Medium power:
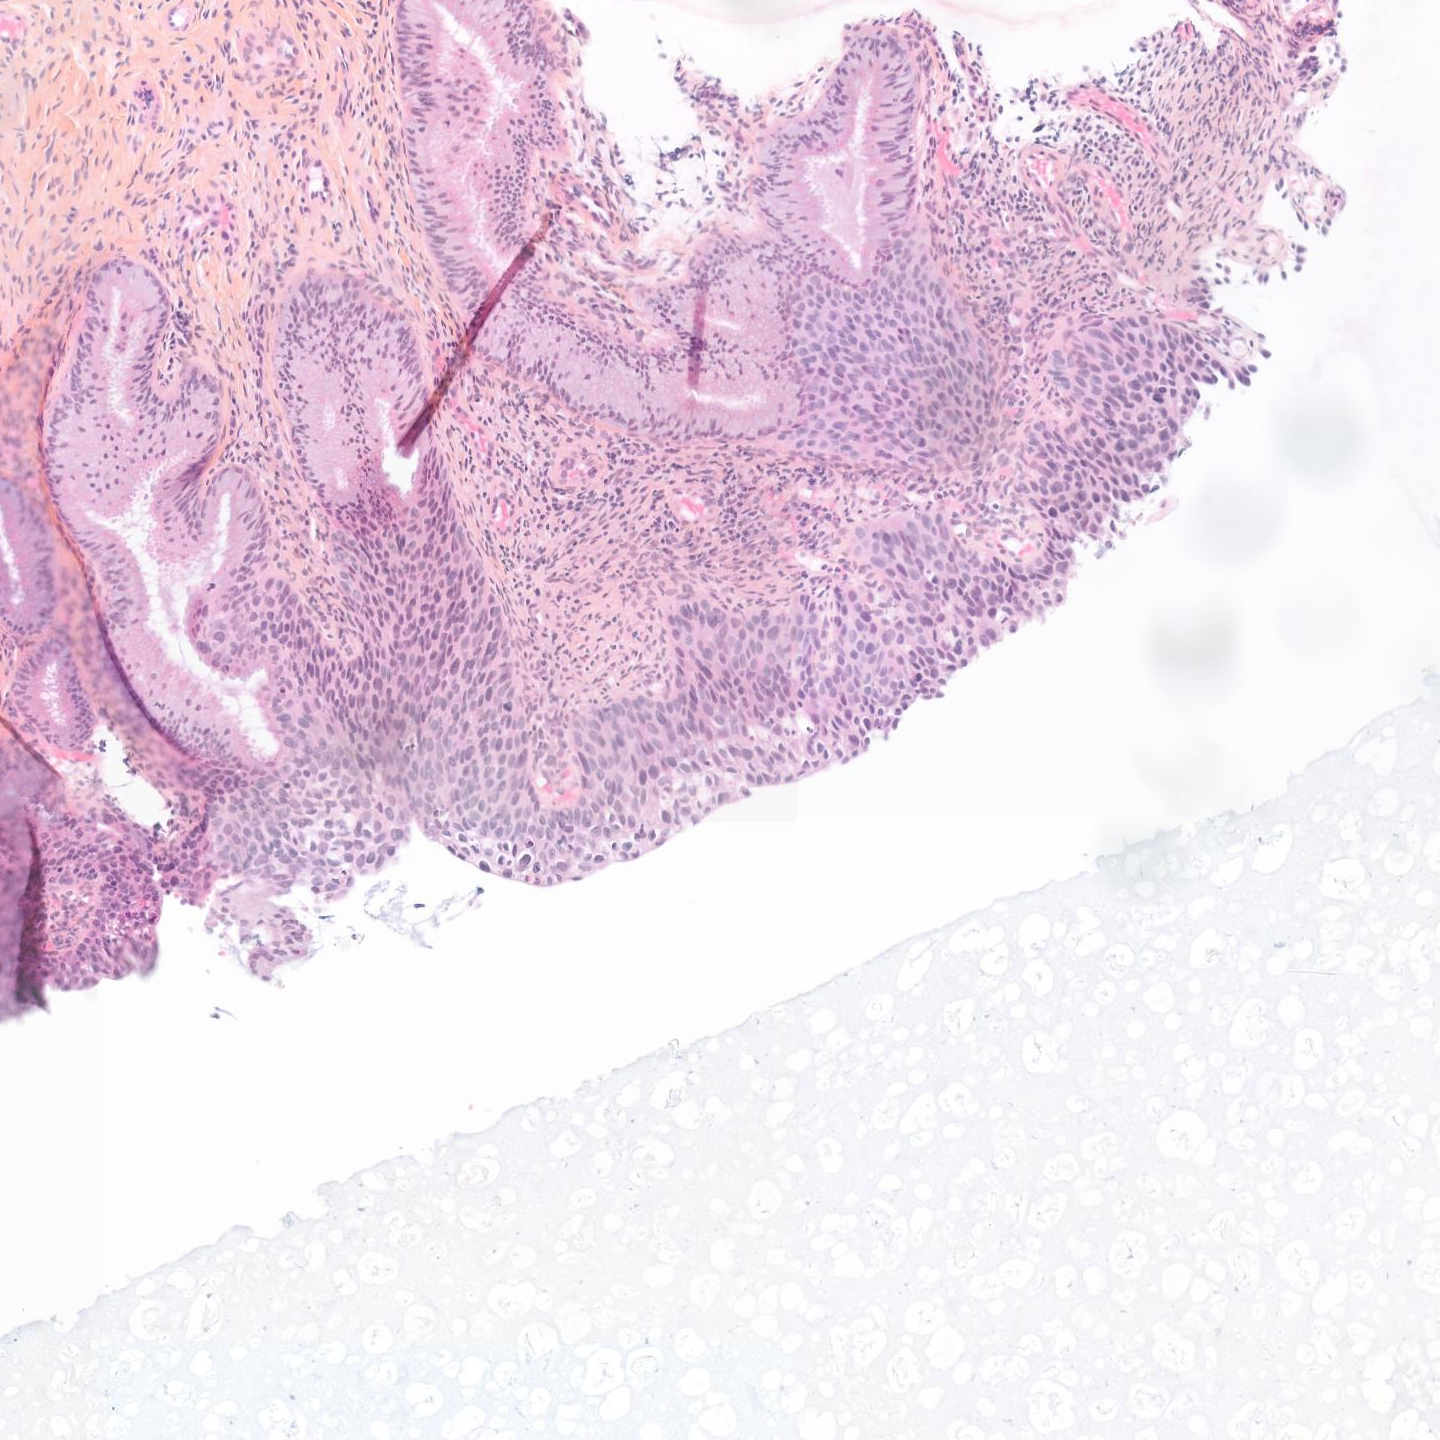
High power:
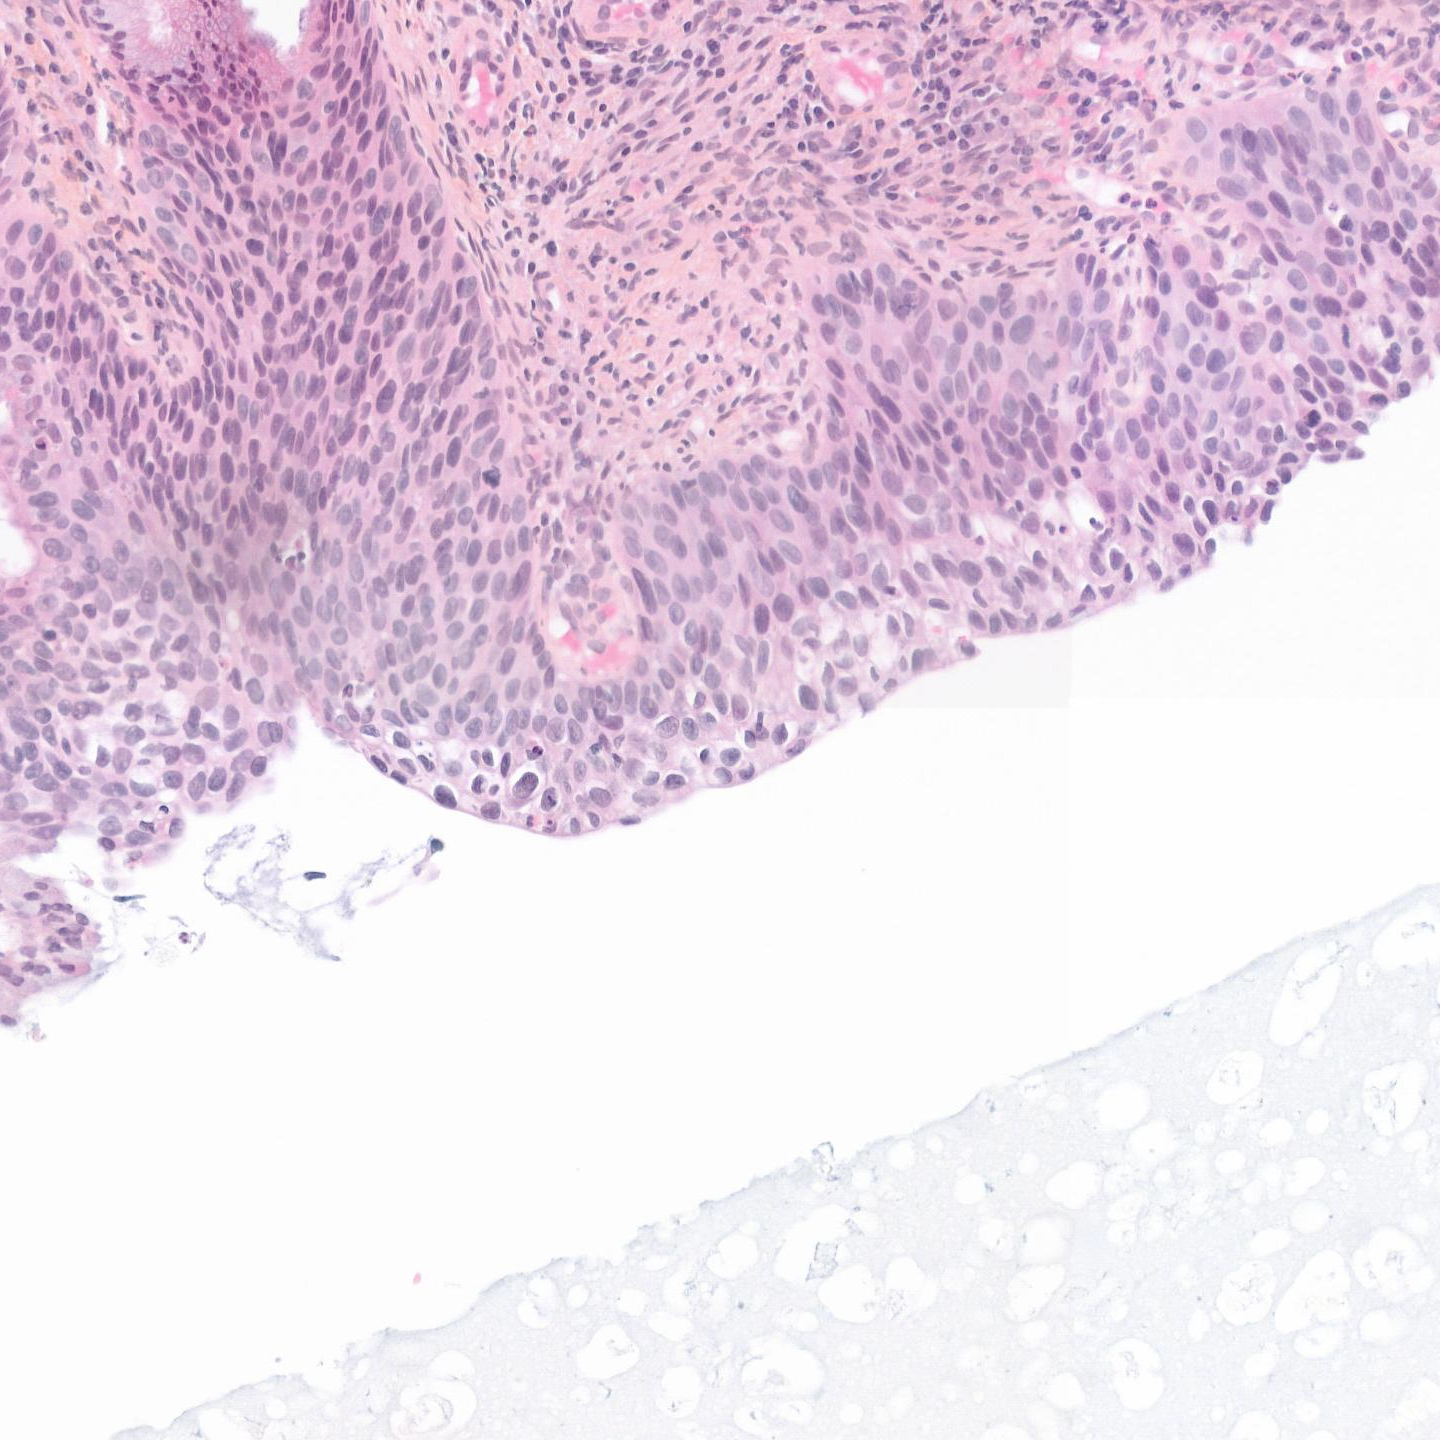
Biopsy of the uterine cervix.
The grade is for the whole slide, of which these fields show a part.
Slide grade: high-grade squamous intraepithelial lesion.